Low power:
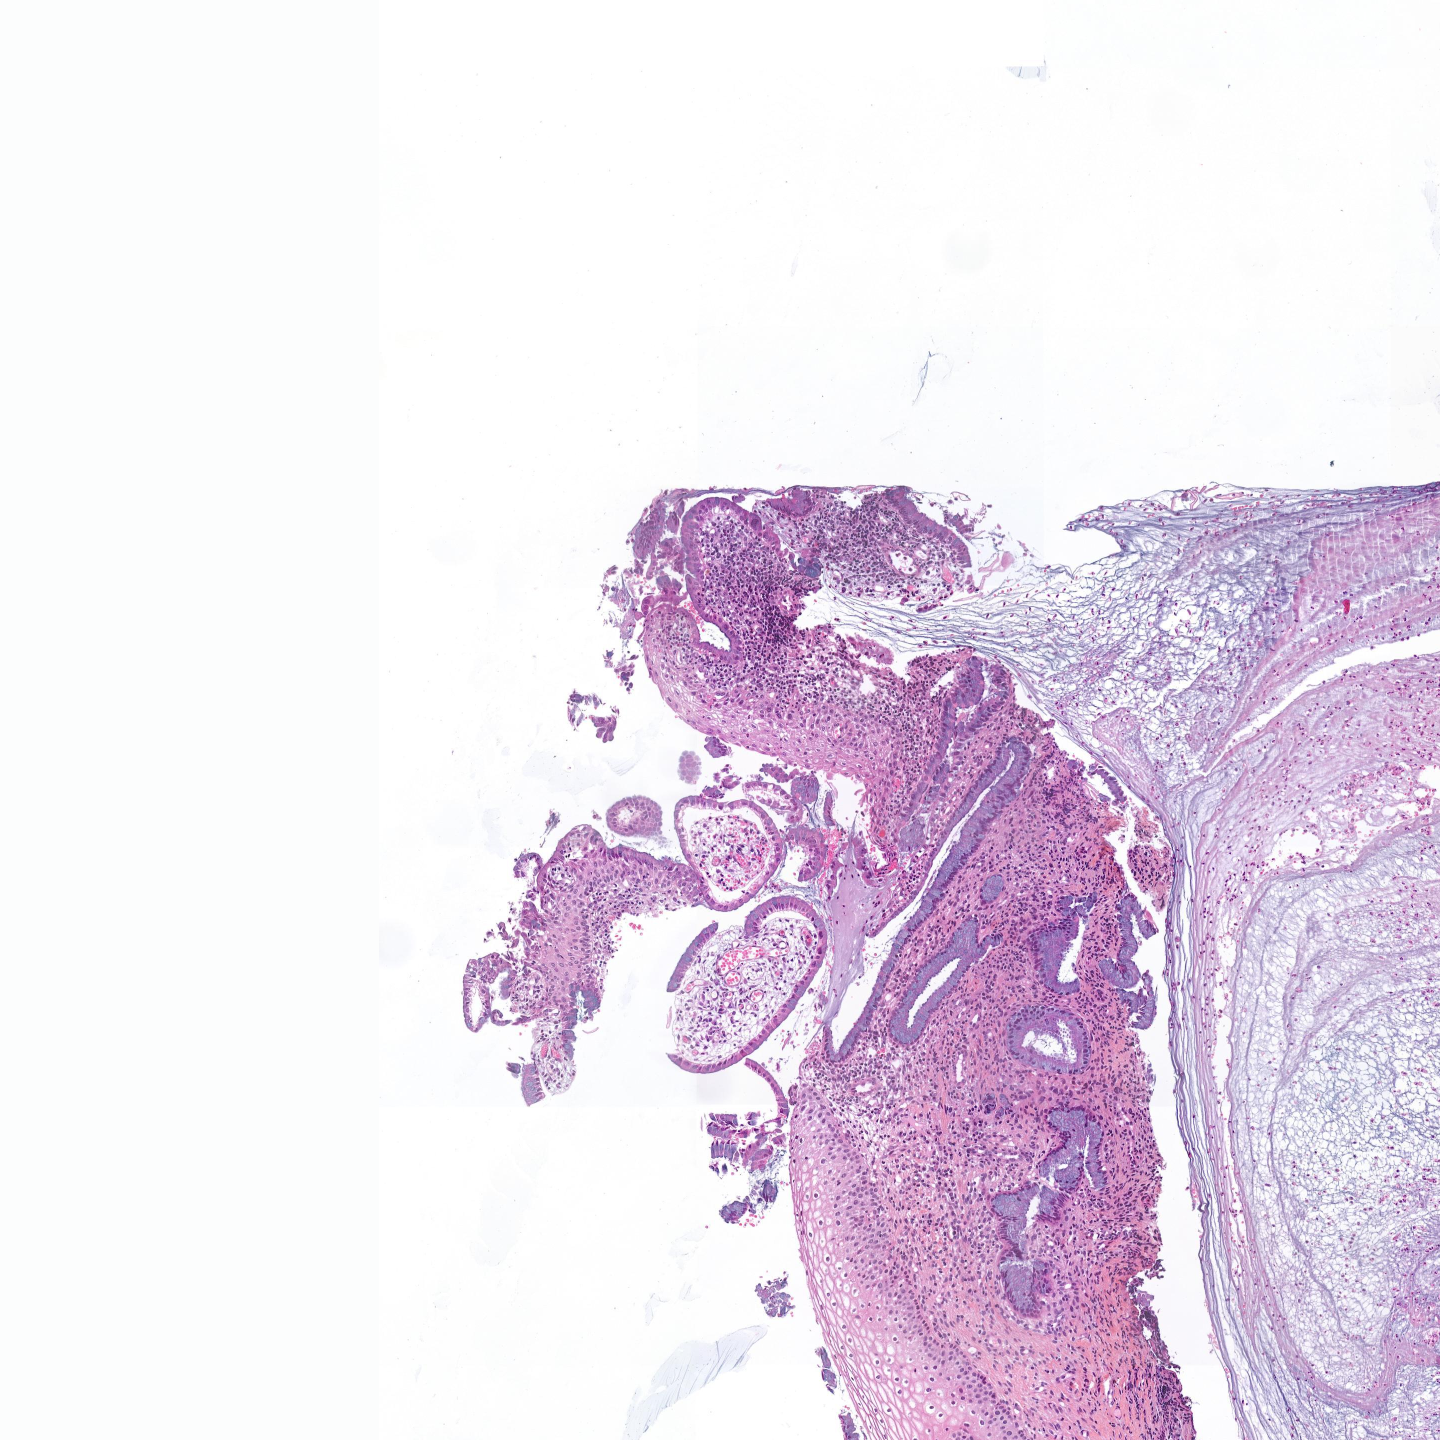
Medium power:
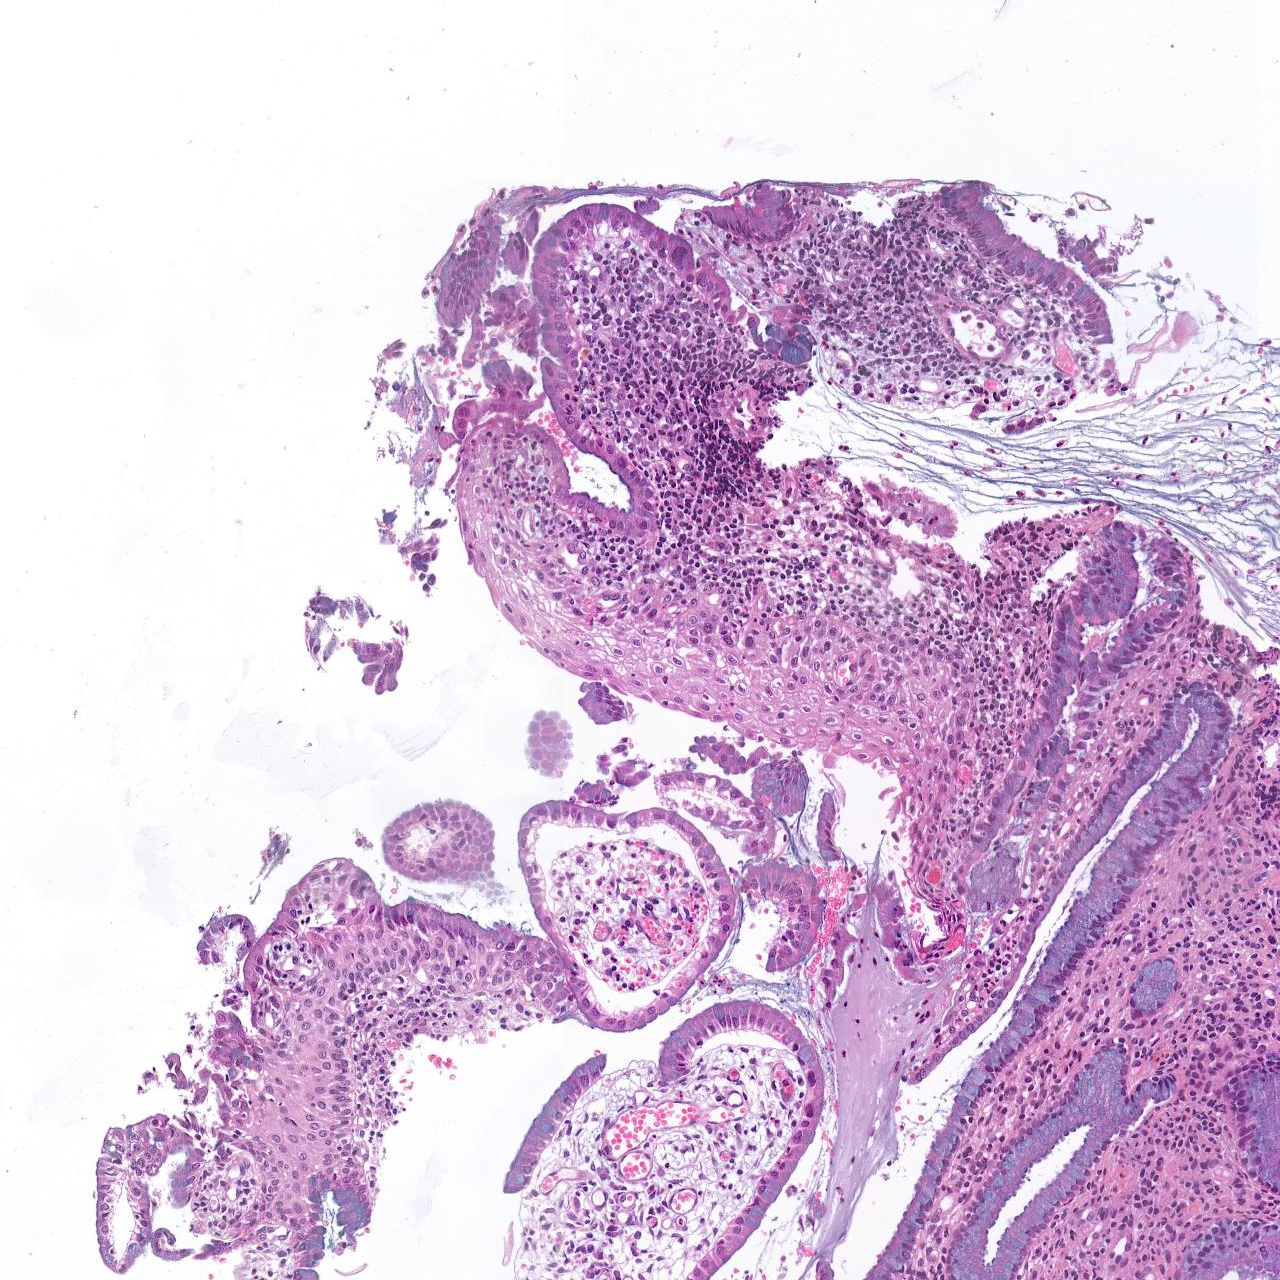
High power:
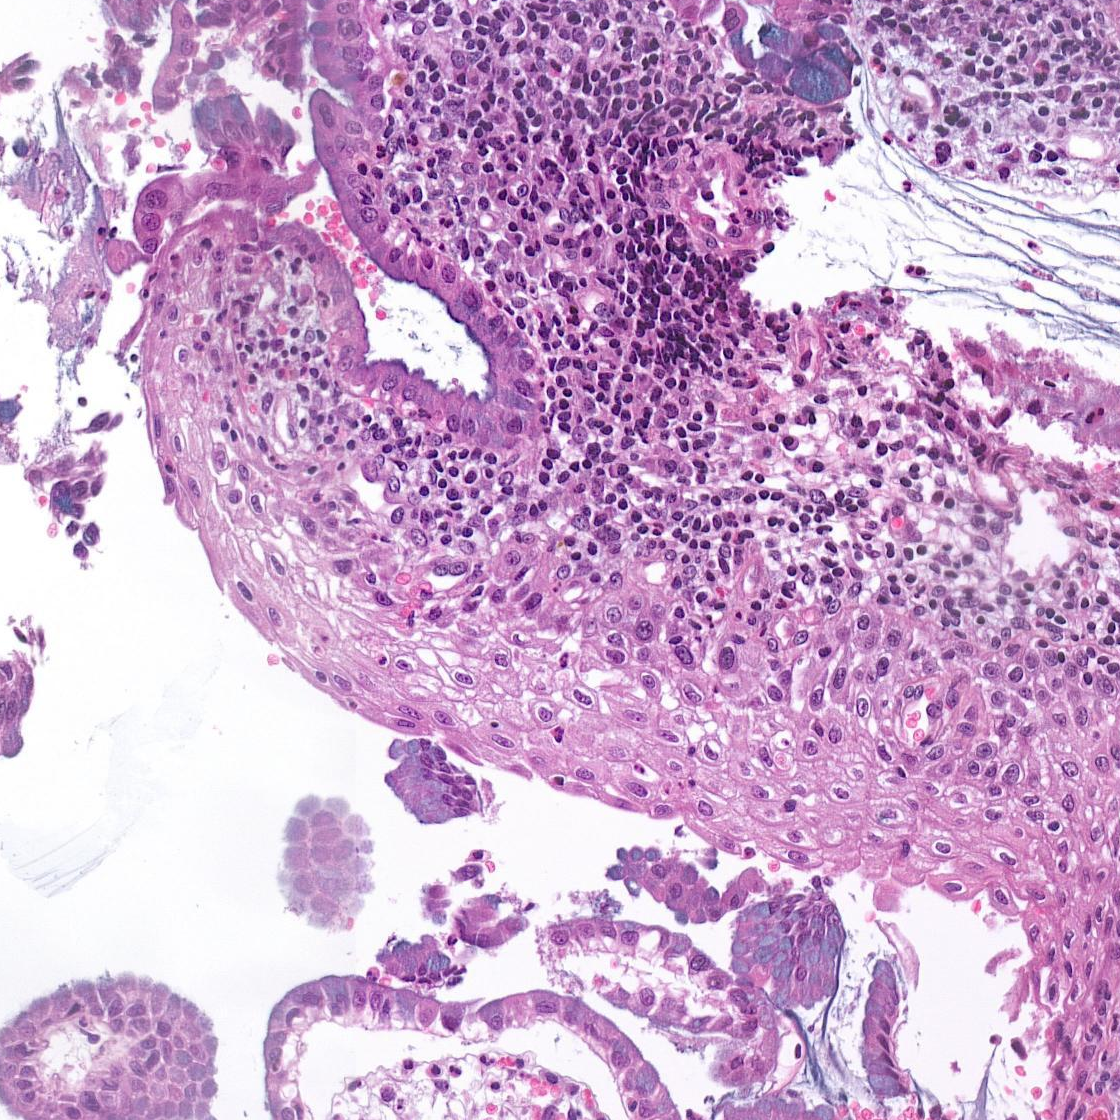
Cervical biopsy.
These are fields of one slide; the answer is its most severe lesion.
Slide grade: LSIL (low-grade squamous intraepithelial lesion).